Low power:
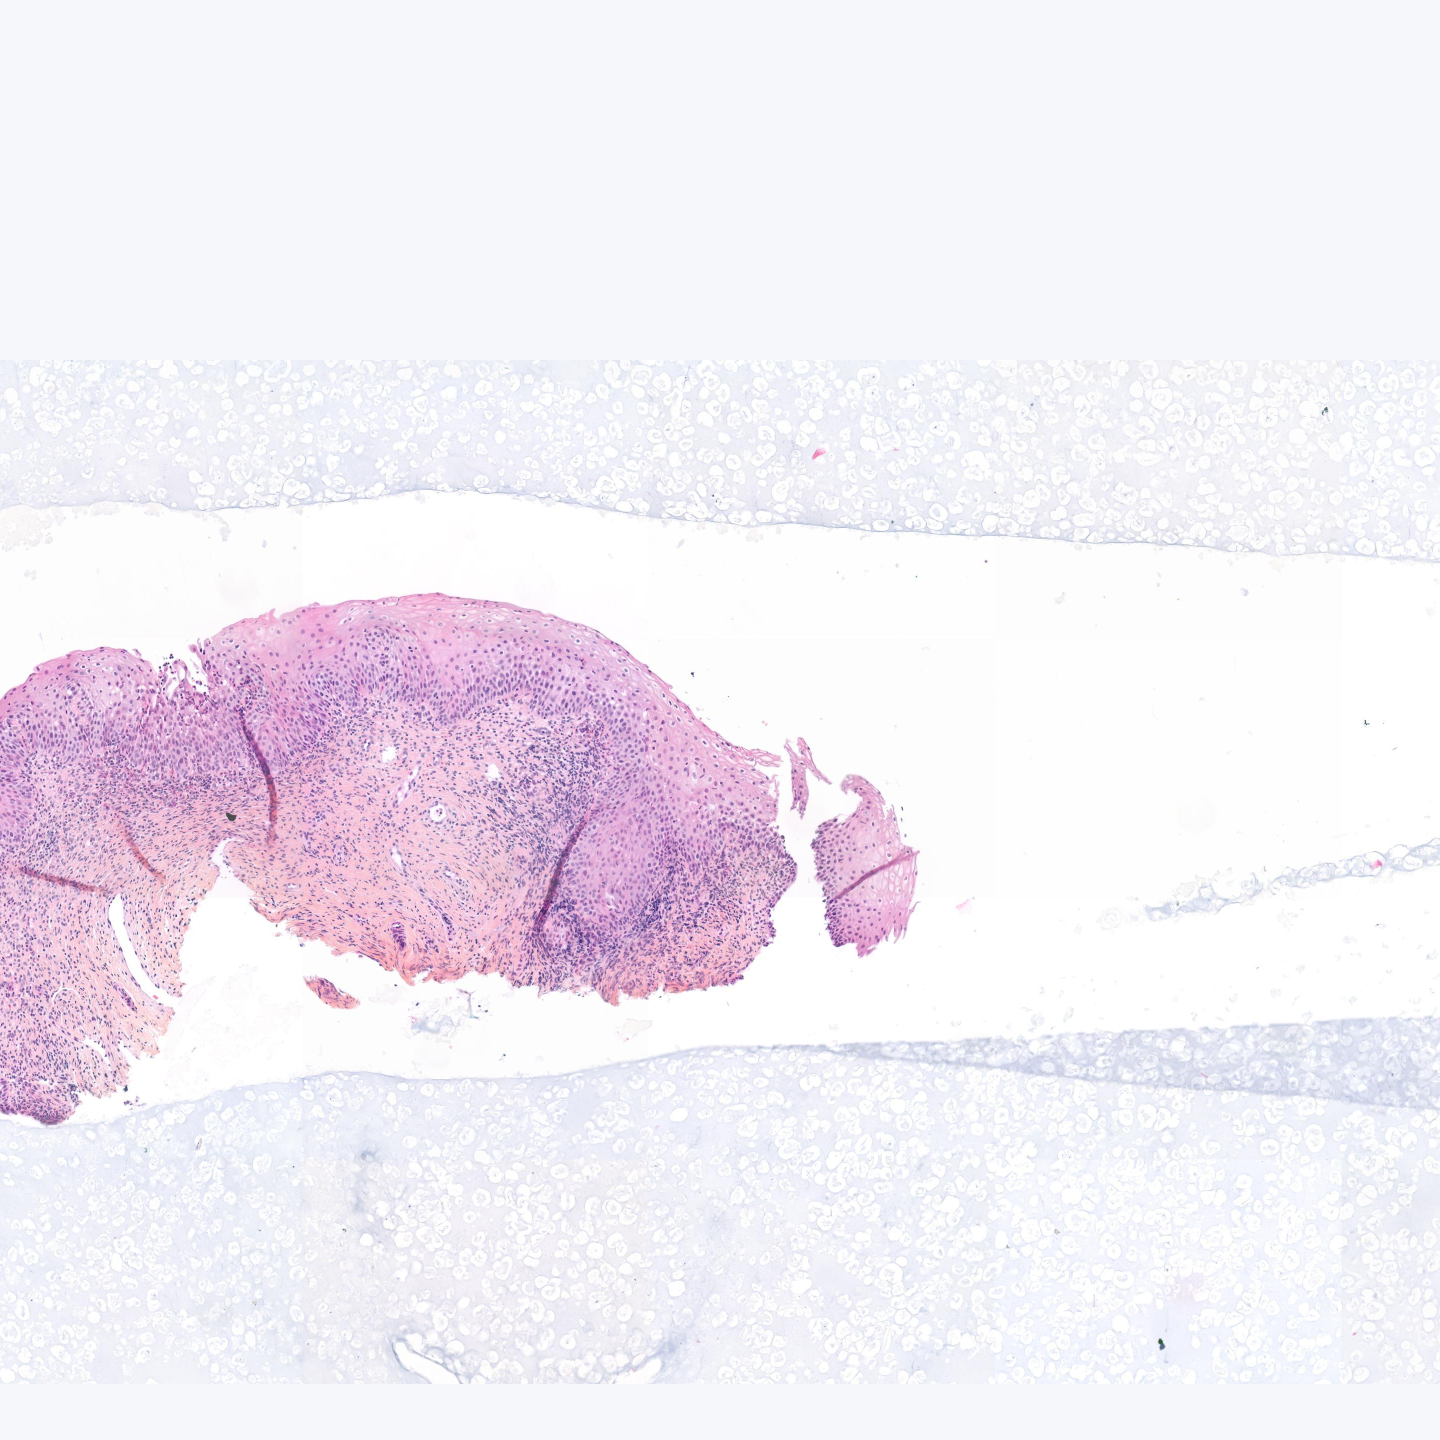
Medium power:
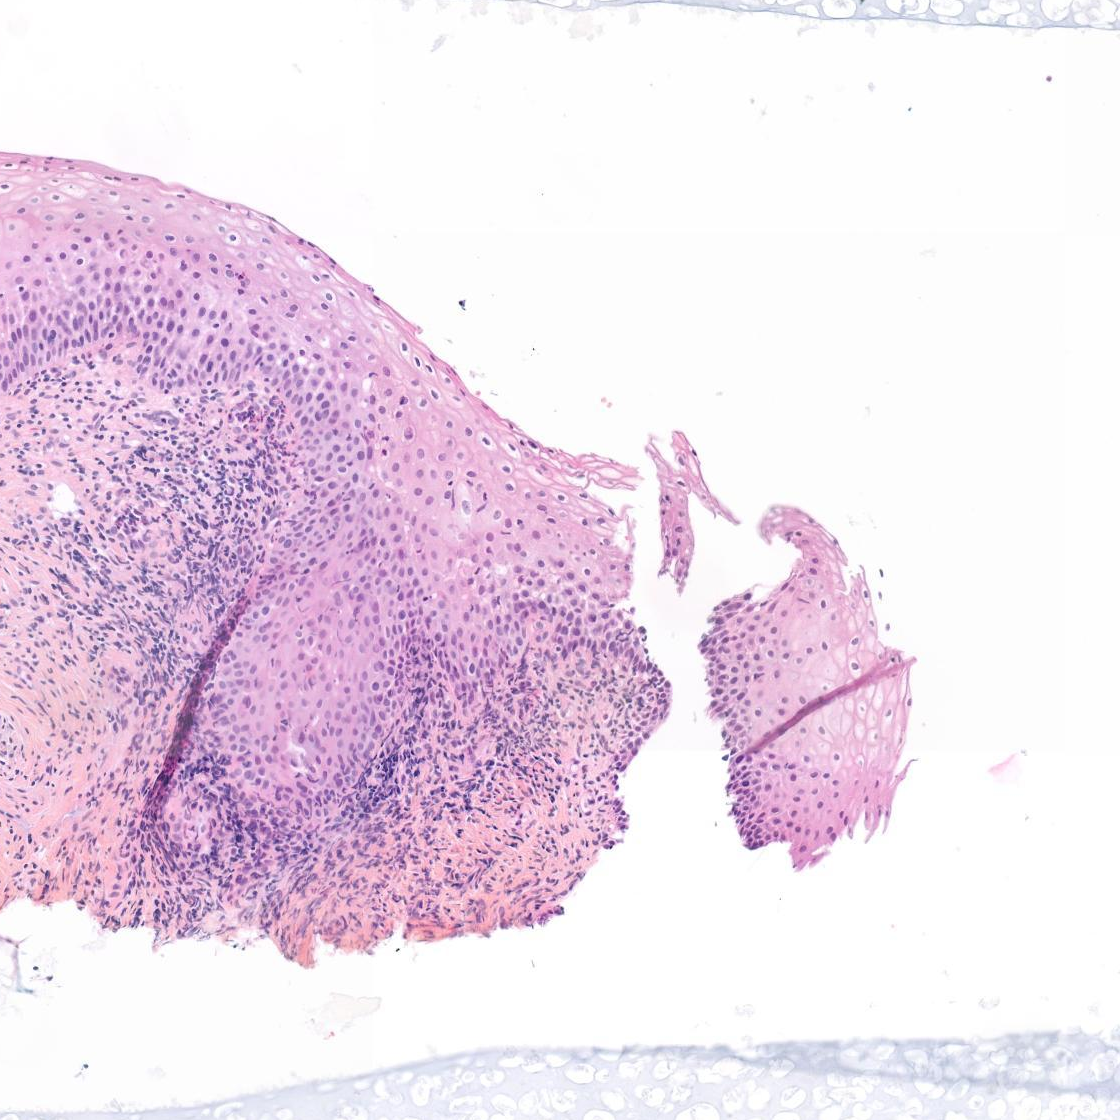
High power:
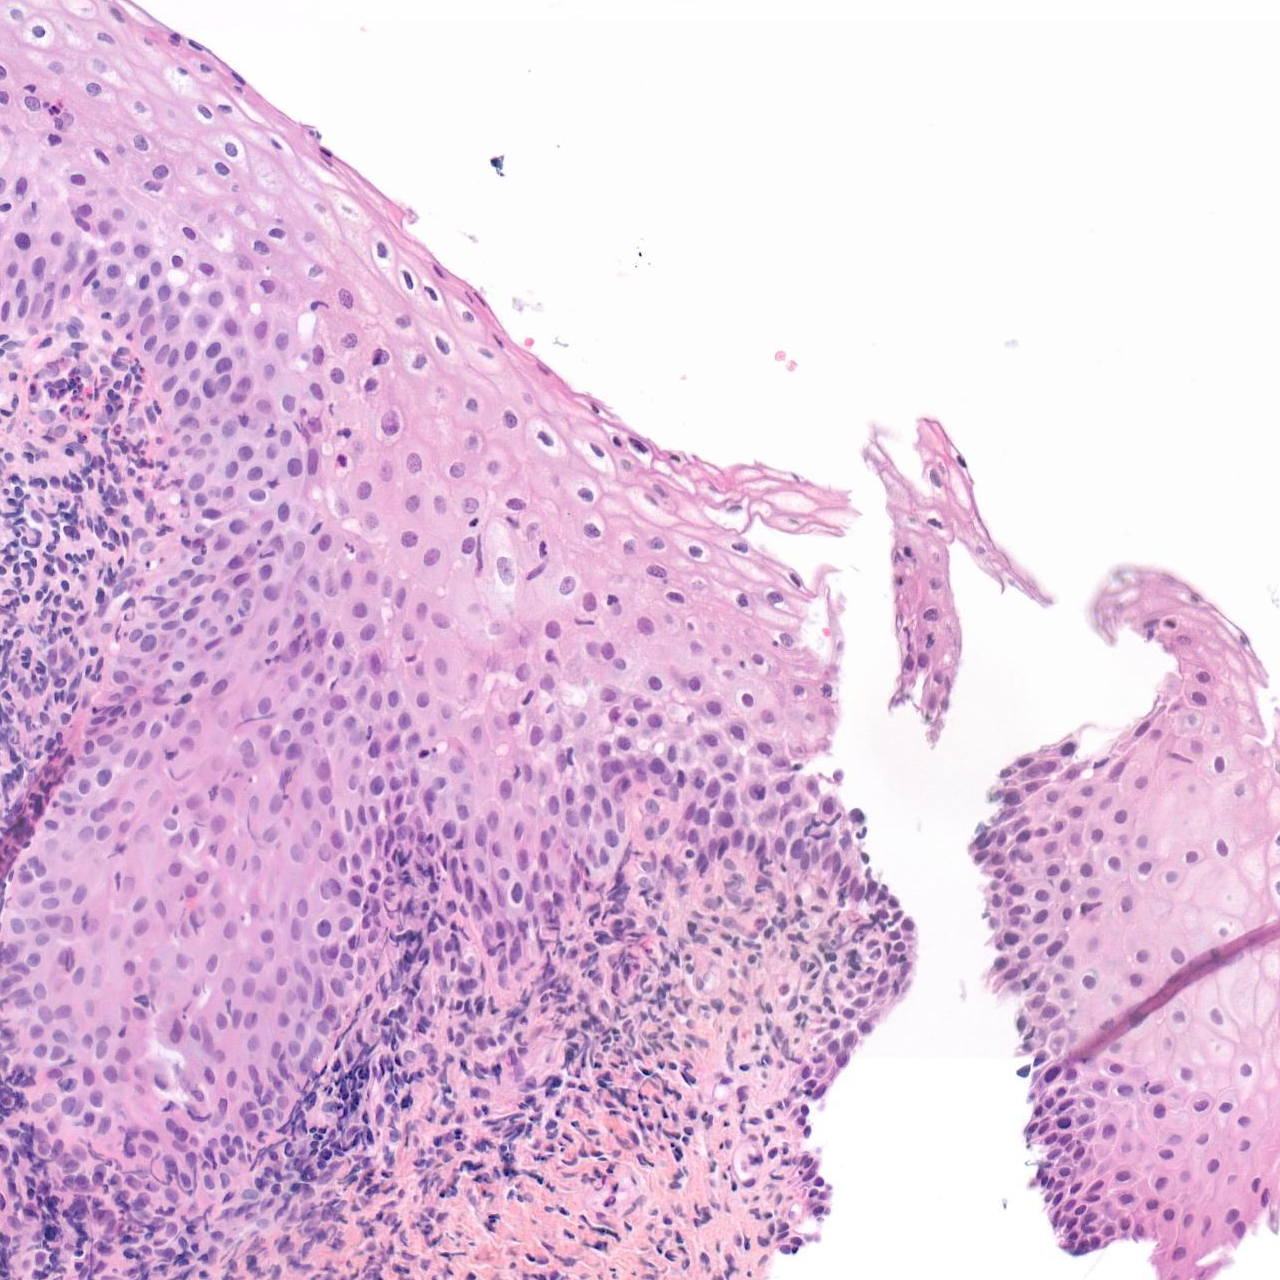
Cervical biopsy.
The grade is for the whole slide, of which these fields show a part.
Most severe finding on the slide: LSIL (low-grade squamous intraepithelial lesion).